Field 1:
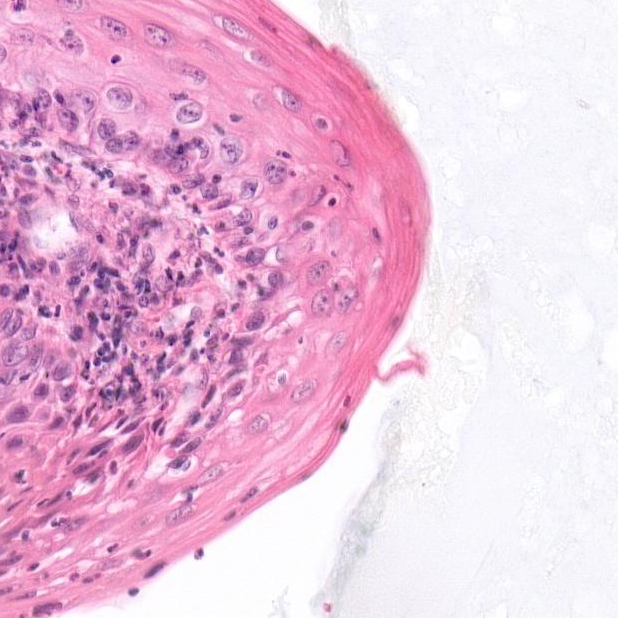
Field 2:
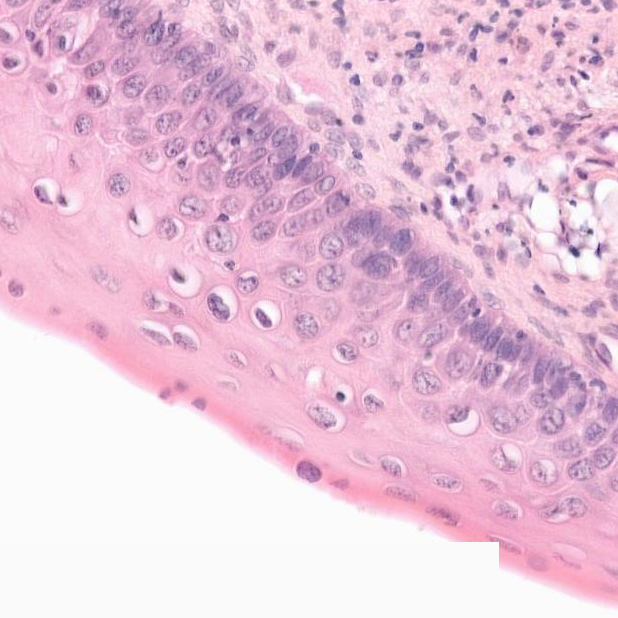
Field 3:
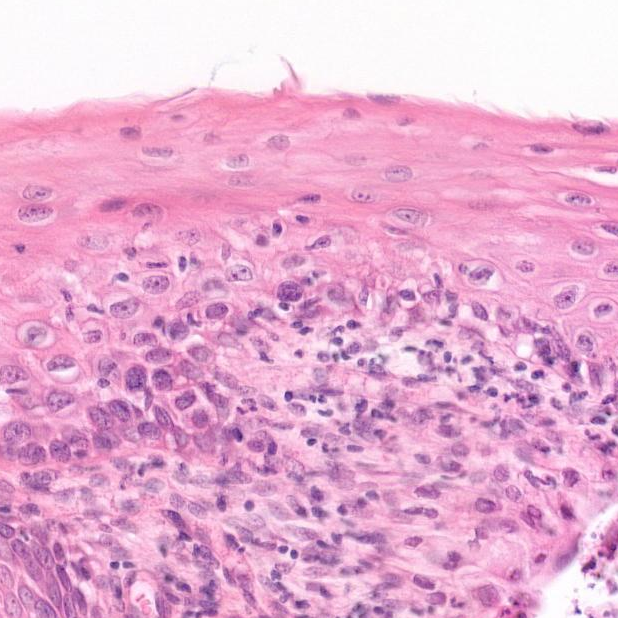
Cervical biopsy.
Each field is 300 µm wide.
Field 1: benign (normal or subnormal).
Field 2: benign (normal or subnormal).
Field 3: benign (normal or subnormal).